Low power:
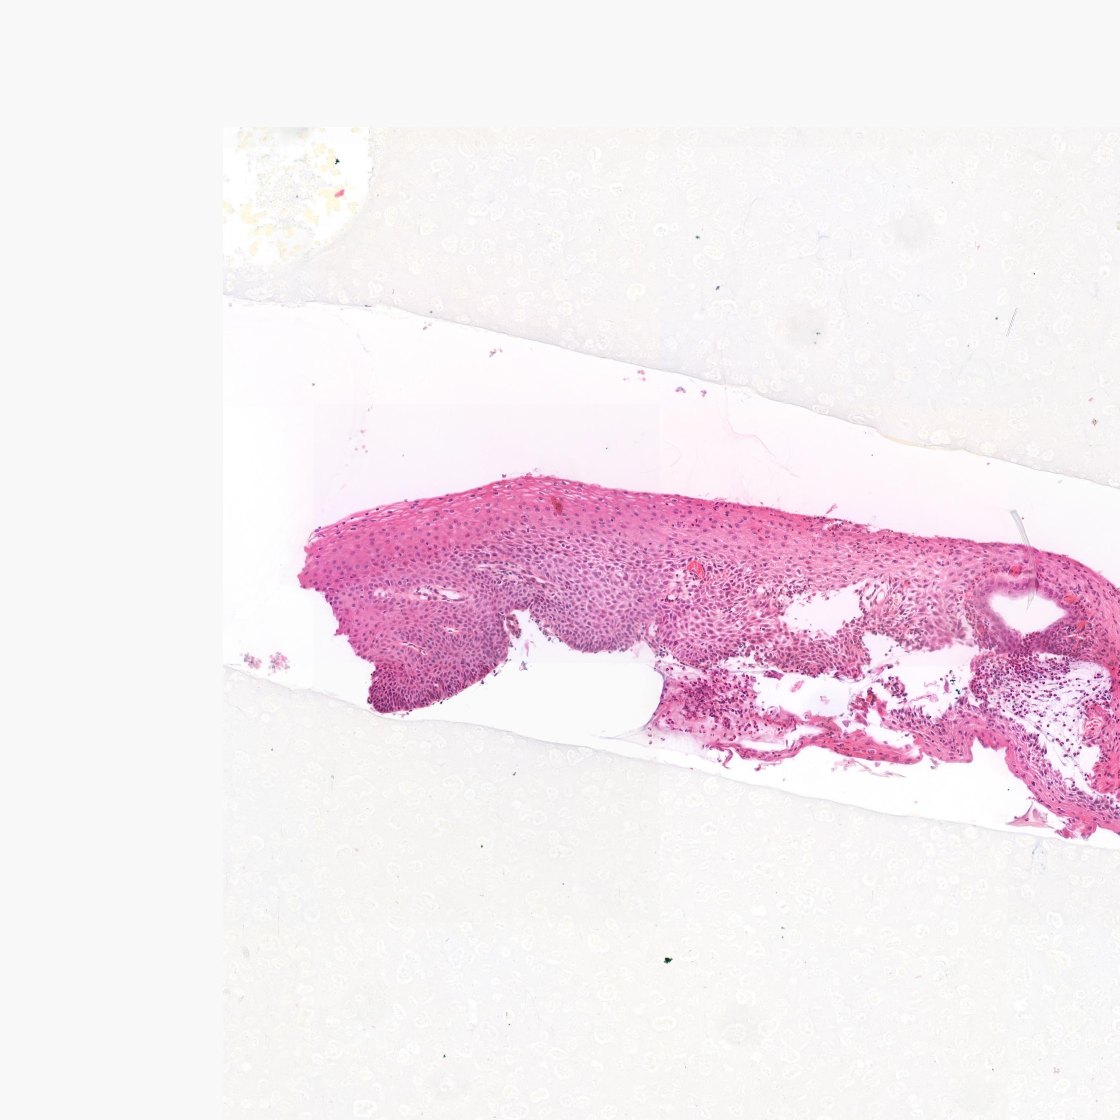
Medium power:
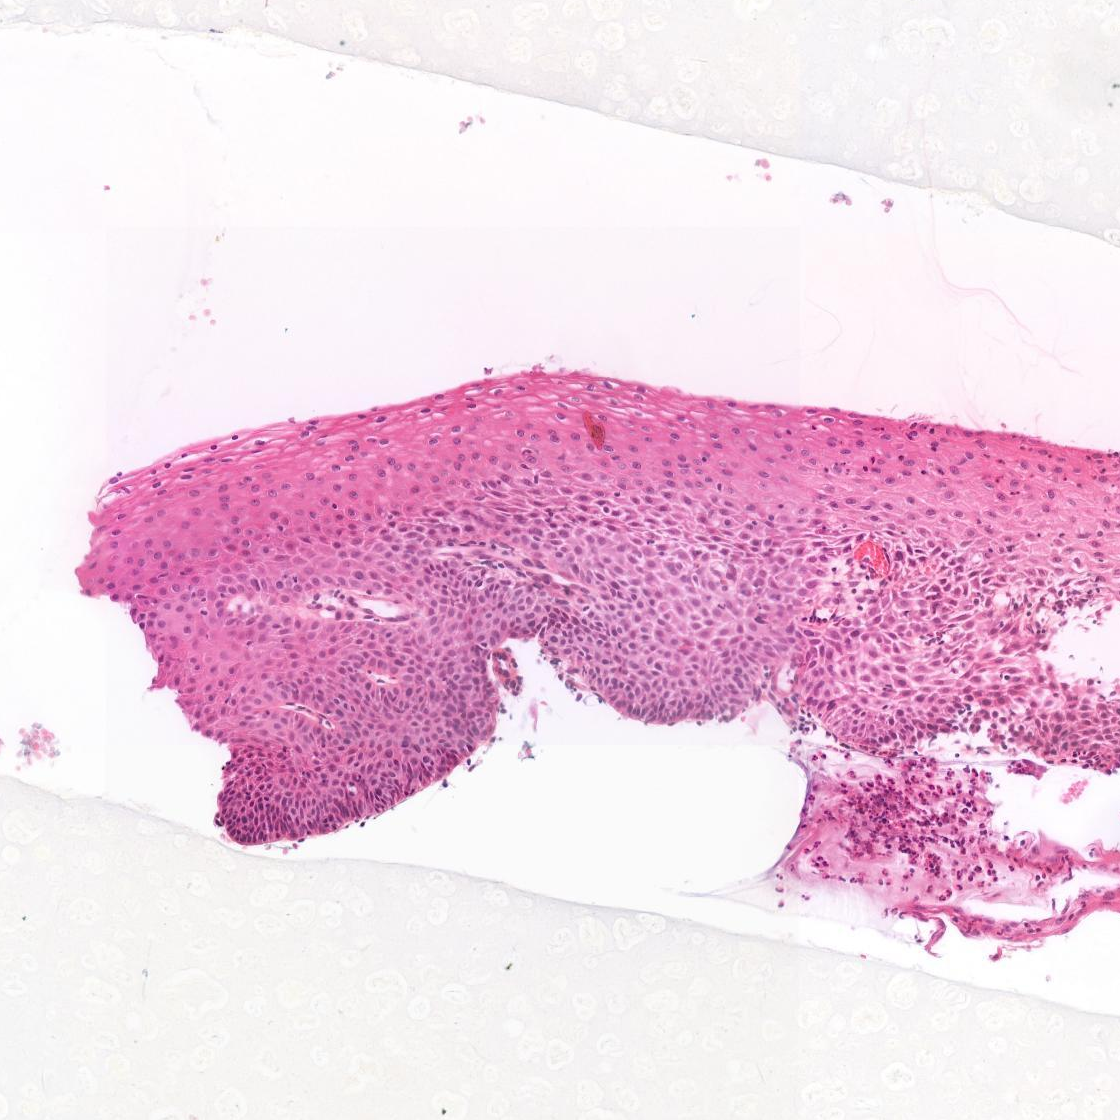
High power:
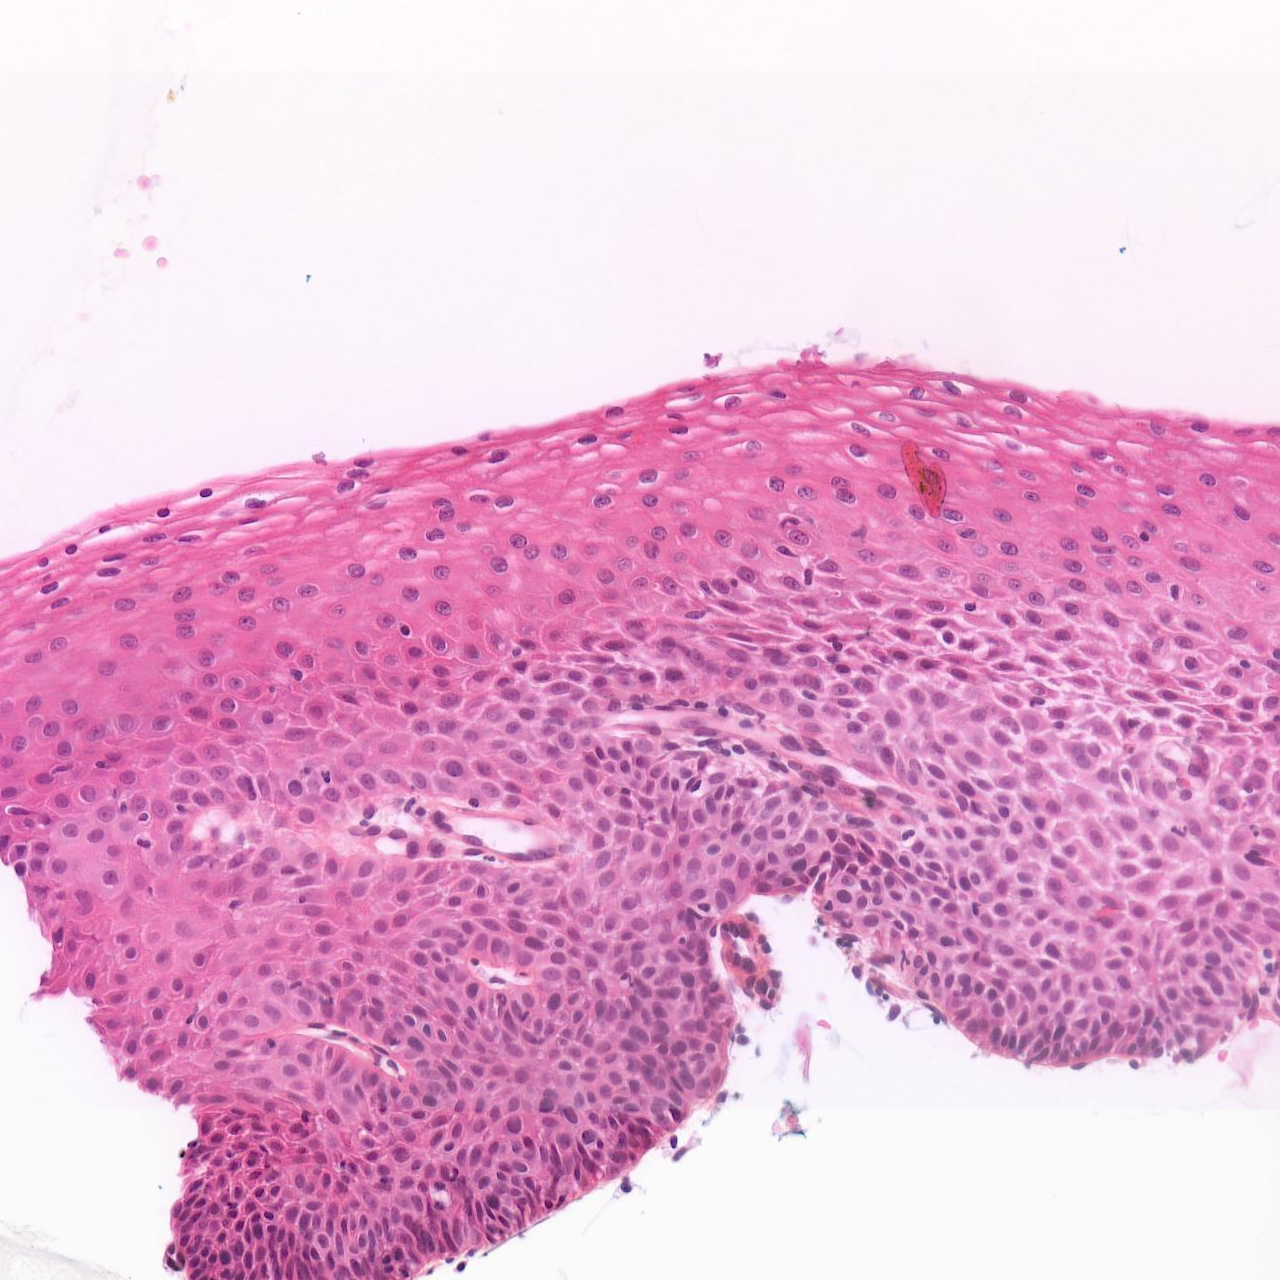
Biopsy of the uterine cervix.
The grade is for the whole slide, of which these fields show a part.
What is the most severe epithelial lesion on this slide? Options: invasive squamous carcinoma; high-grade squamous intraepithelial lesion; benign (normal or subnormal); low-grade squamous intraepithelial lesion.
Benign (normal or subnormal).